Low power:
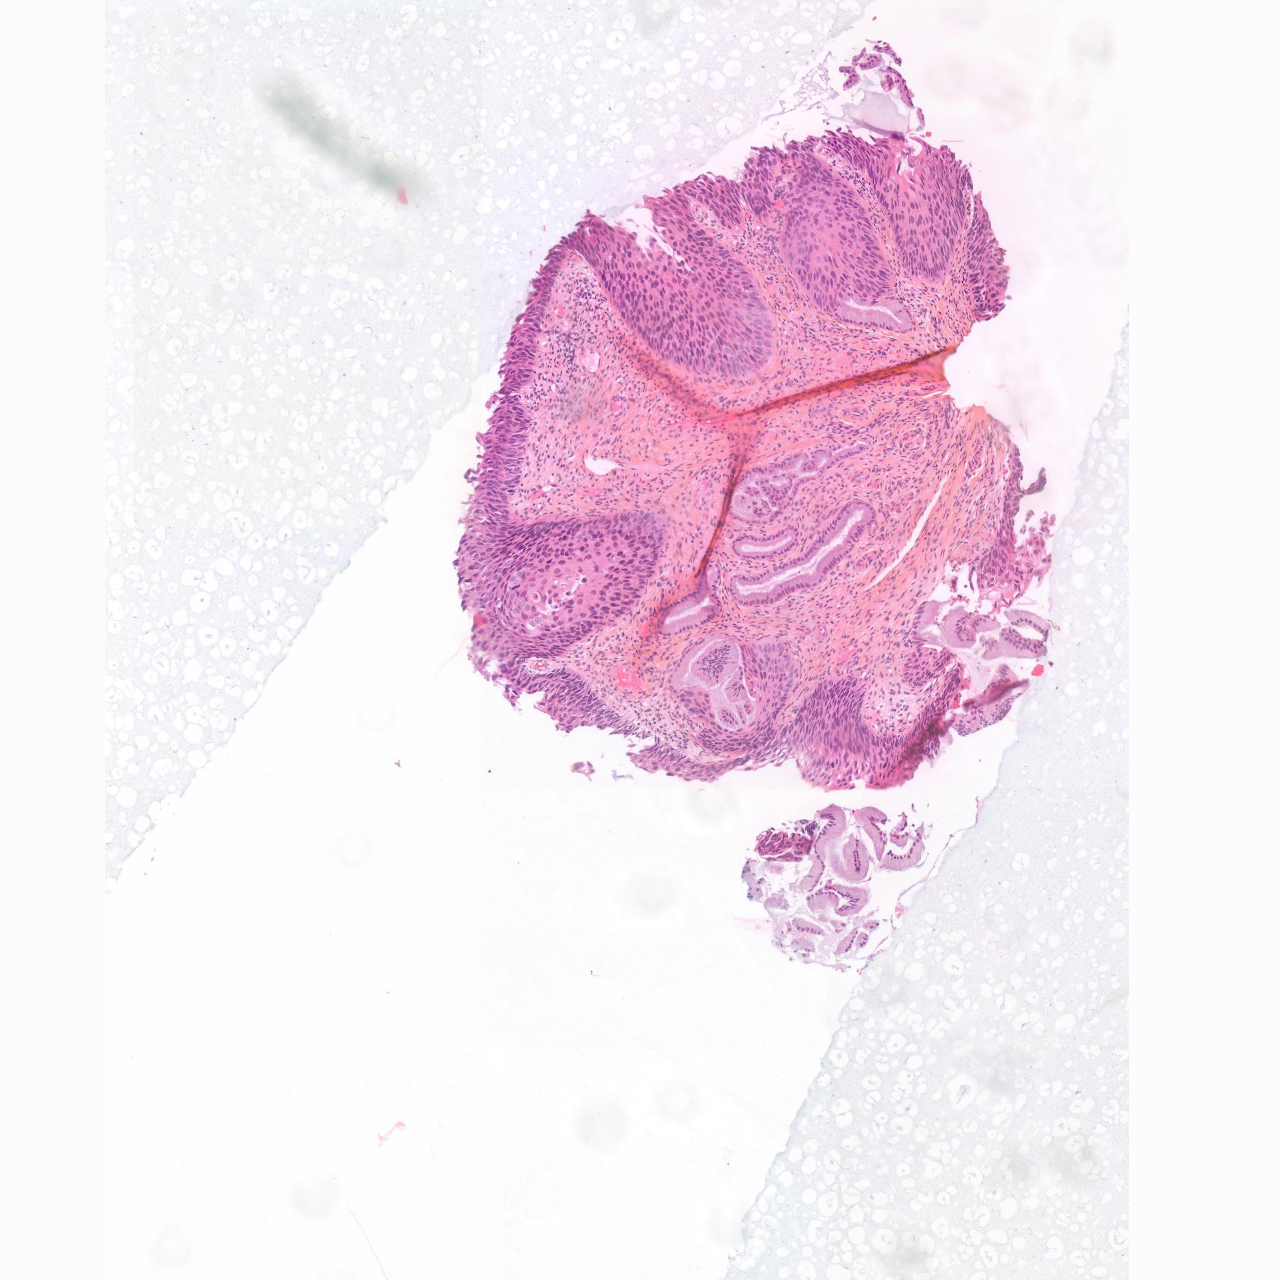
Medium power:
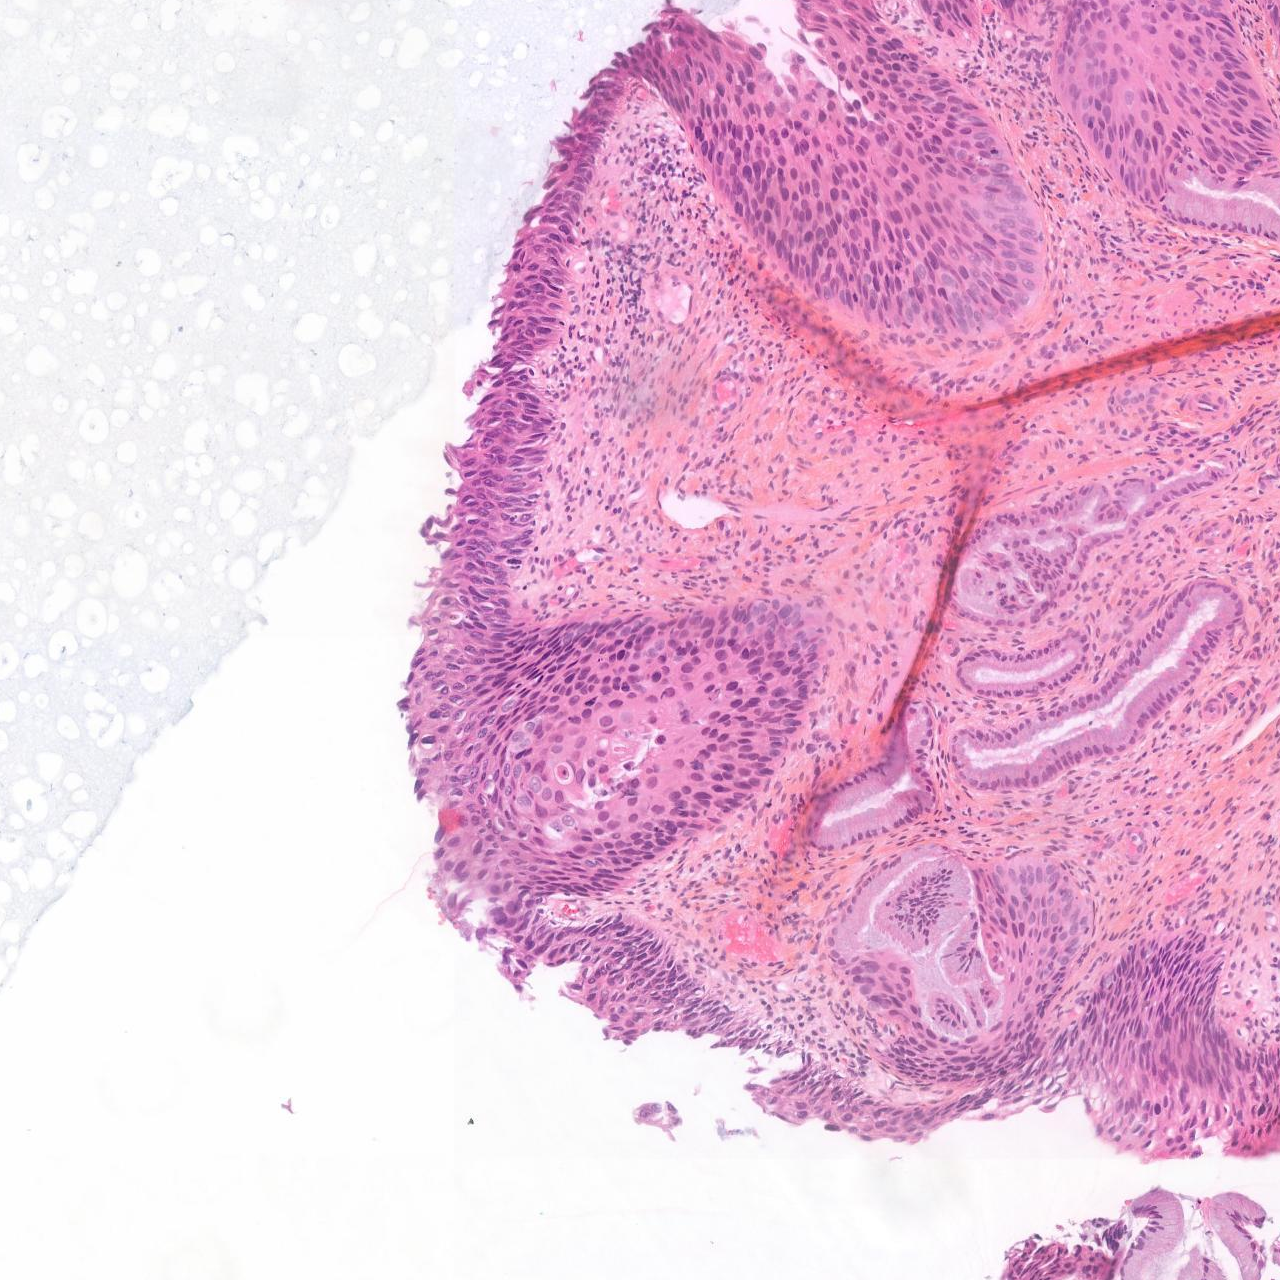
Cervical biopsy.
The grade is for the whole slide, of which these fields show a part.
HSIL (high-grade squamous intraepithelial lesion).